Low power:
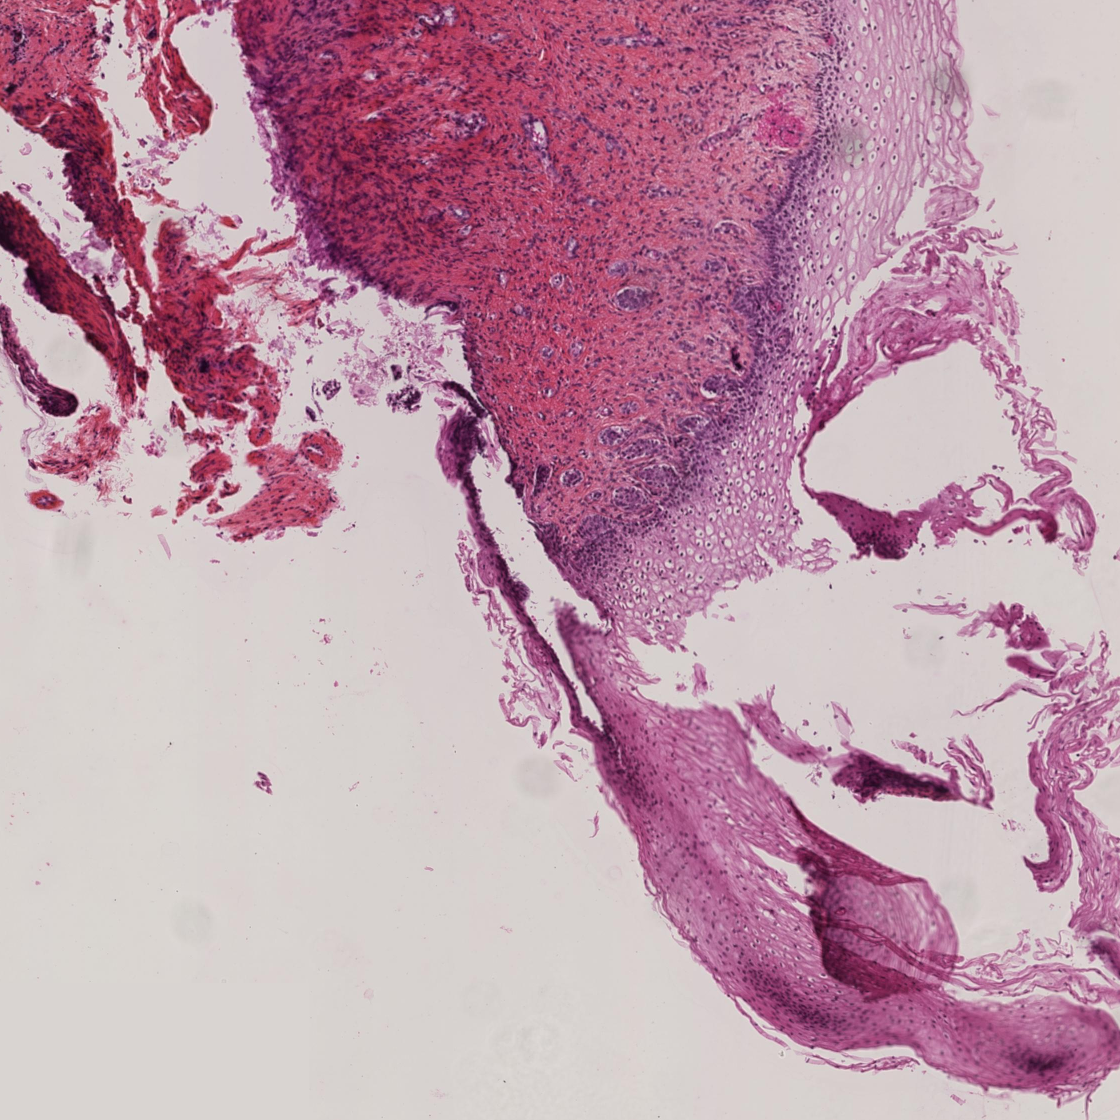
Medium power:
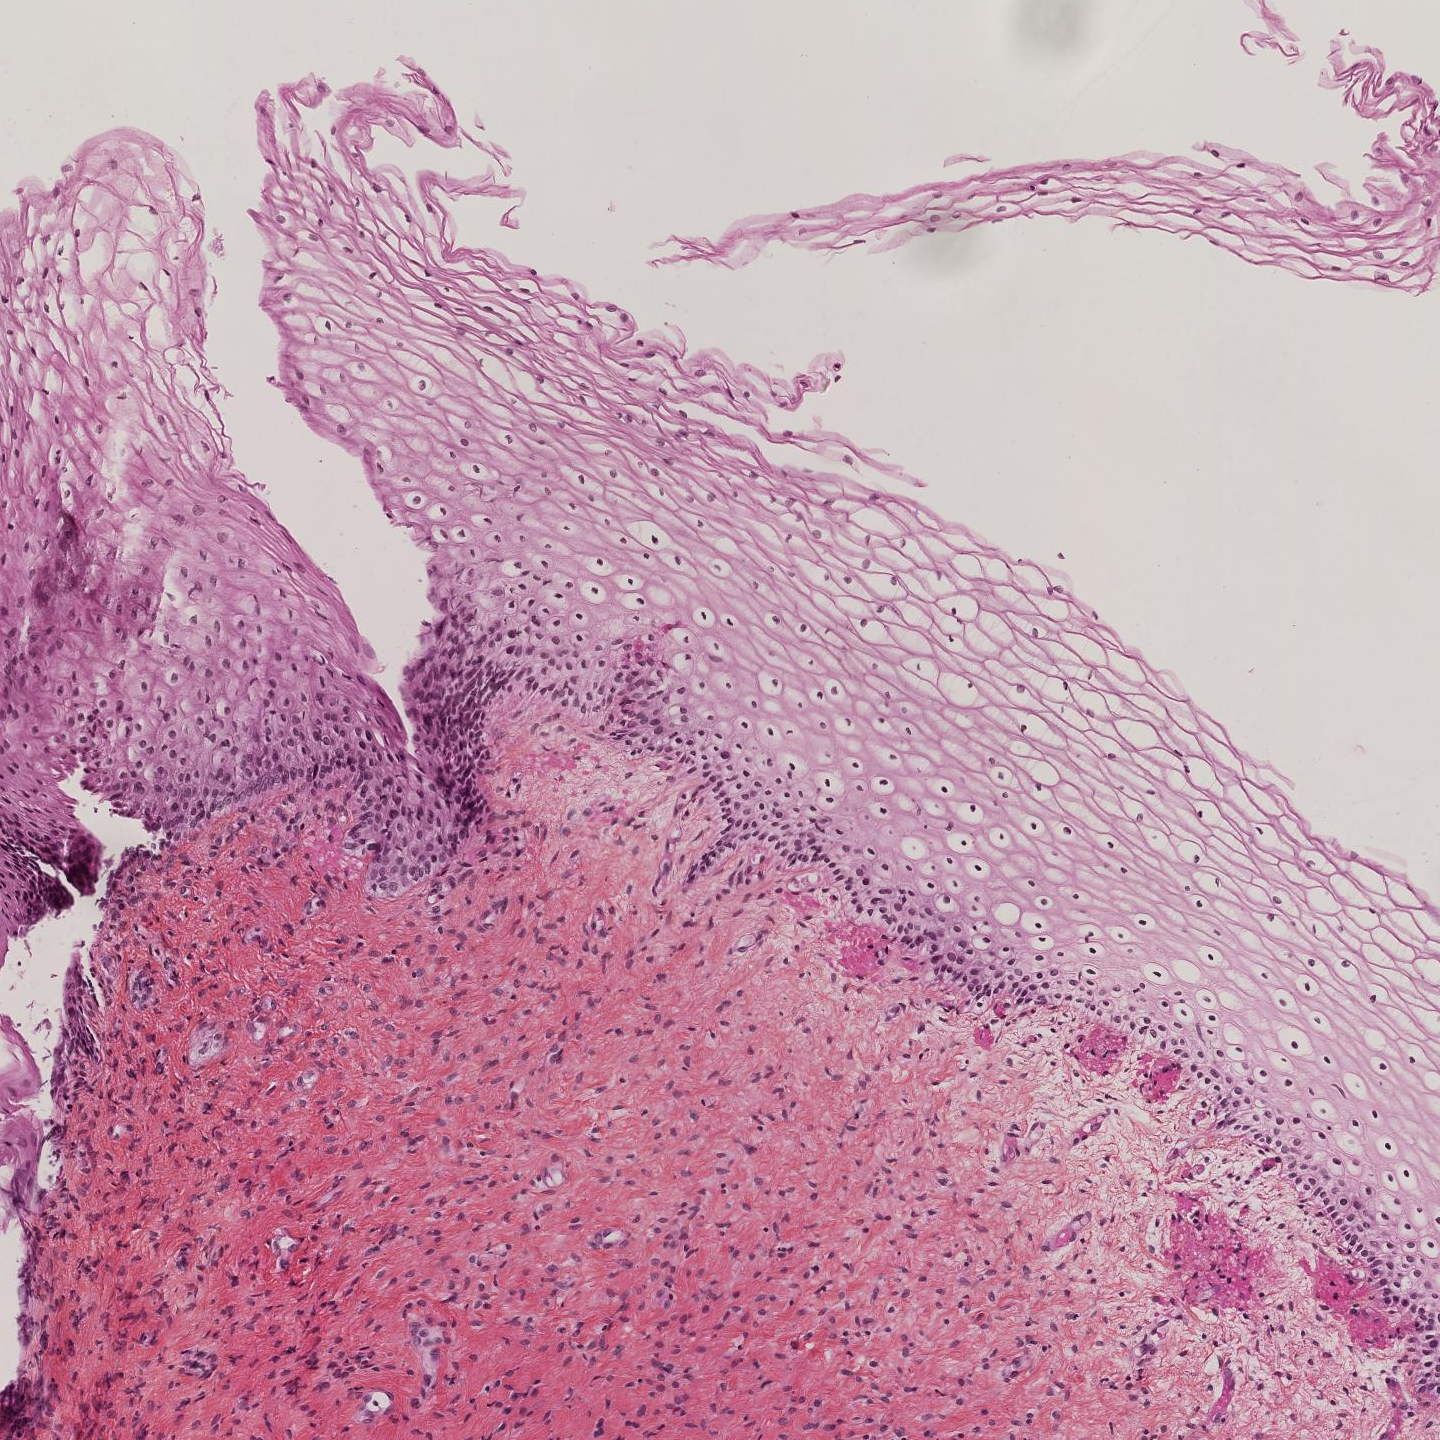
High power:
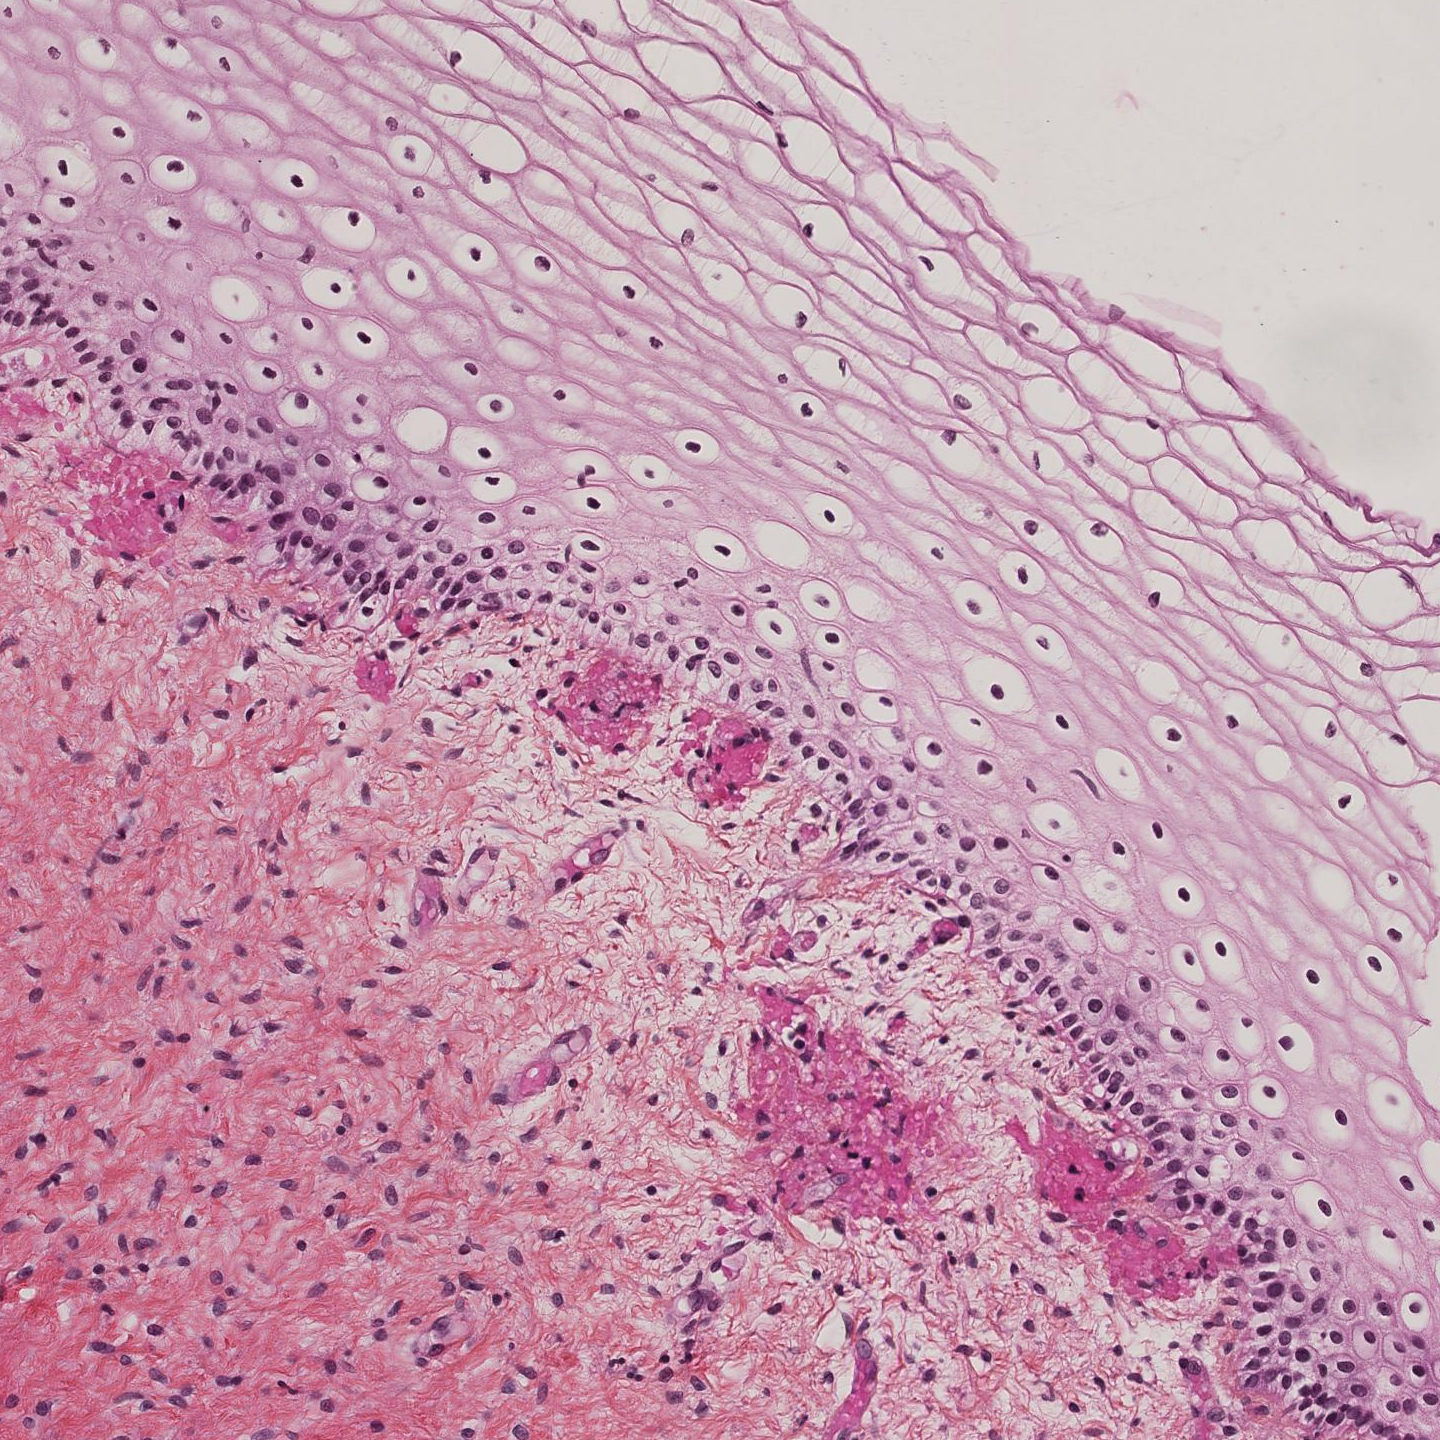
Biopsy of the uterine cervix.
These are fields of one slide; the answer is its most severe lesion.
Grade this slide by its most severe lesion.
Most severe finding on the slide: benign (normal or subnormal).